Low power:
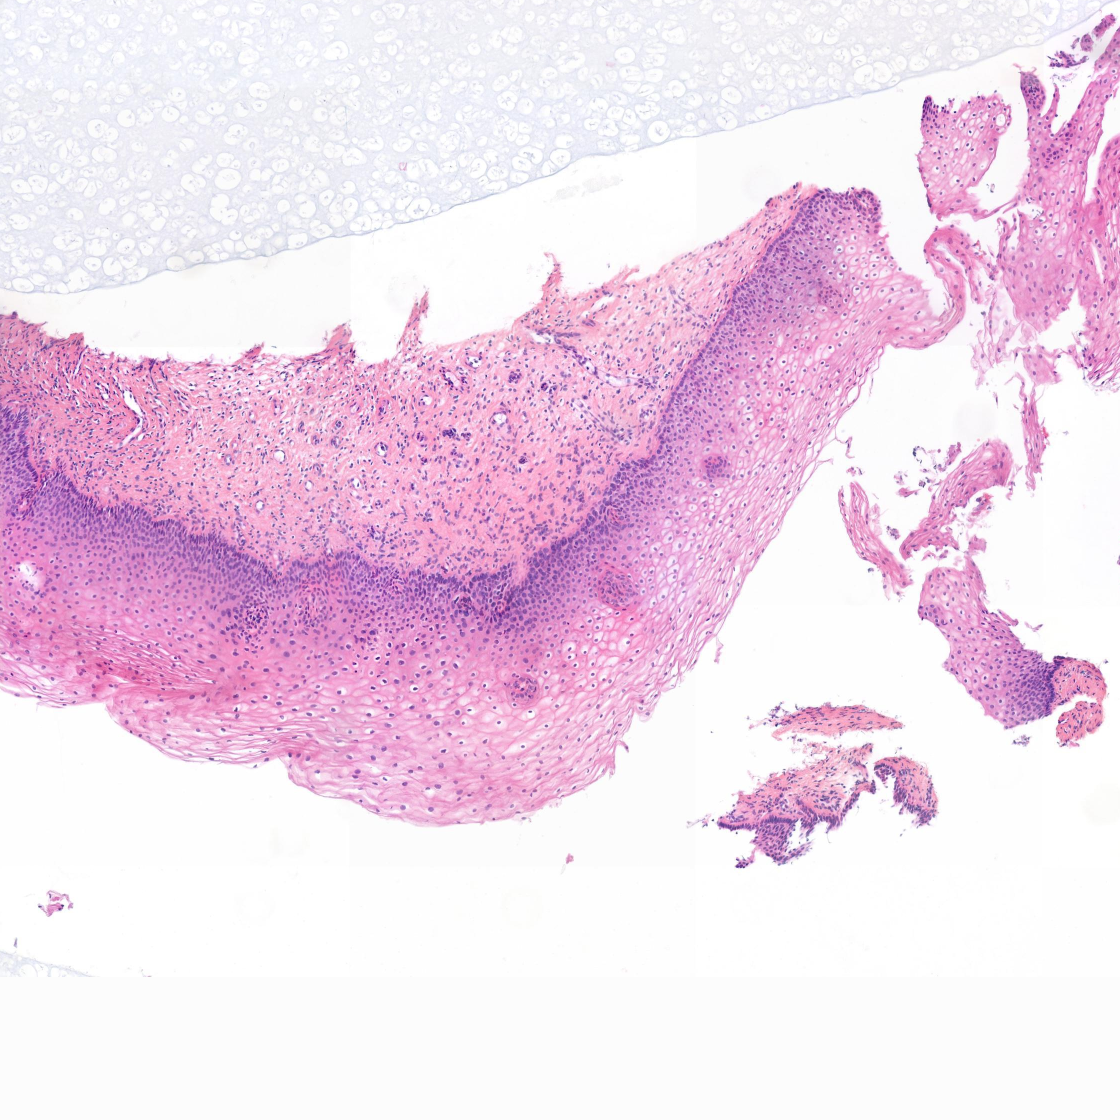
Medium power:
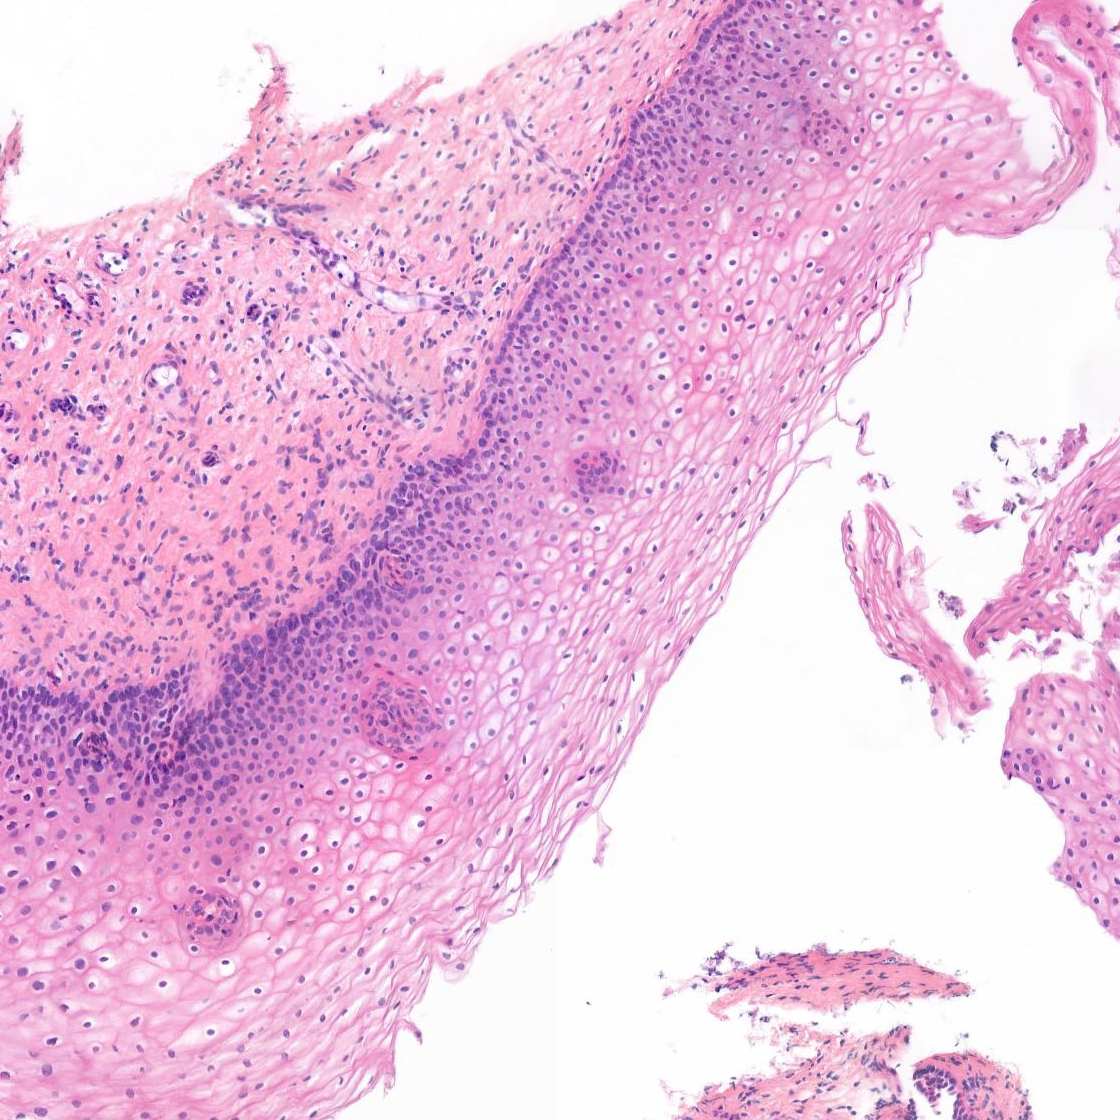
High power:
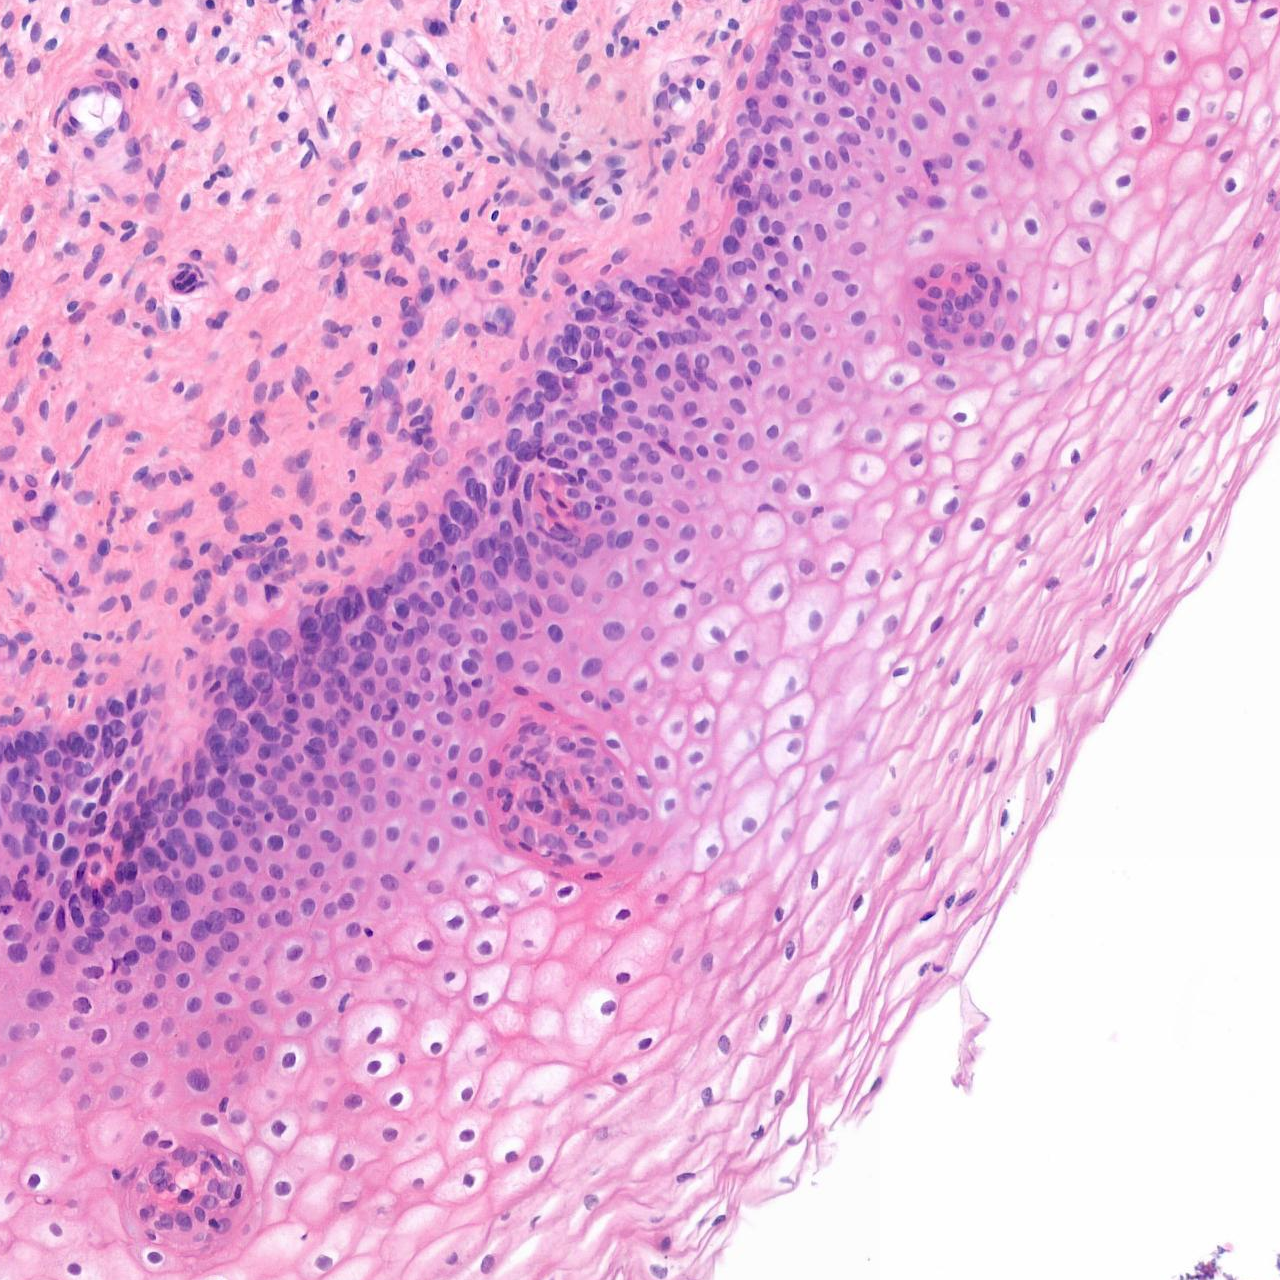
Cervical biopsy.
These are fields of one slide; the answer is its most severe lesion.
Slide grade: benign (normal or subnormal).